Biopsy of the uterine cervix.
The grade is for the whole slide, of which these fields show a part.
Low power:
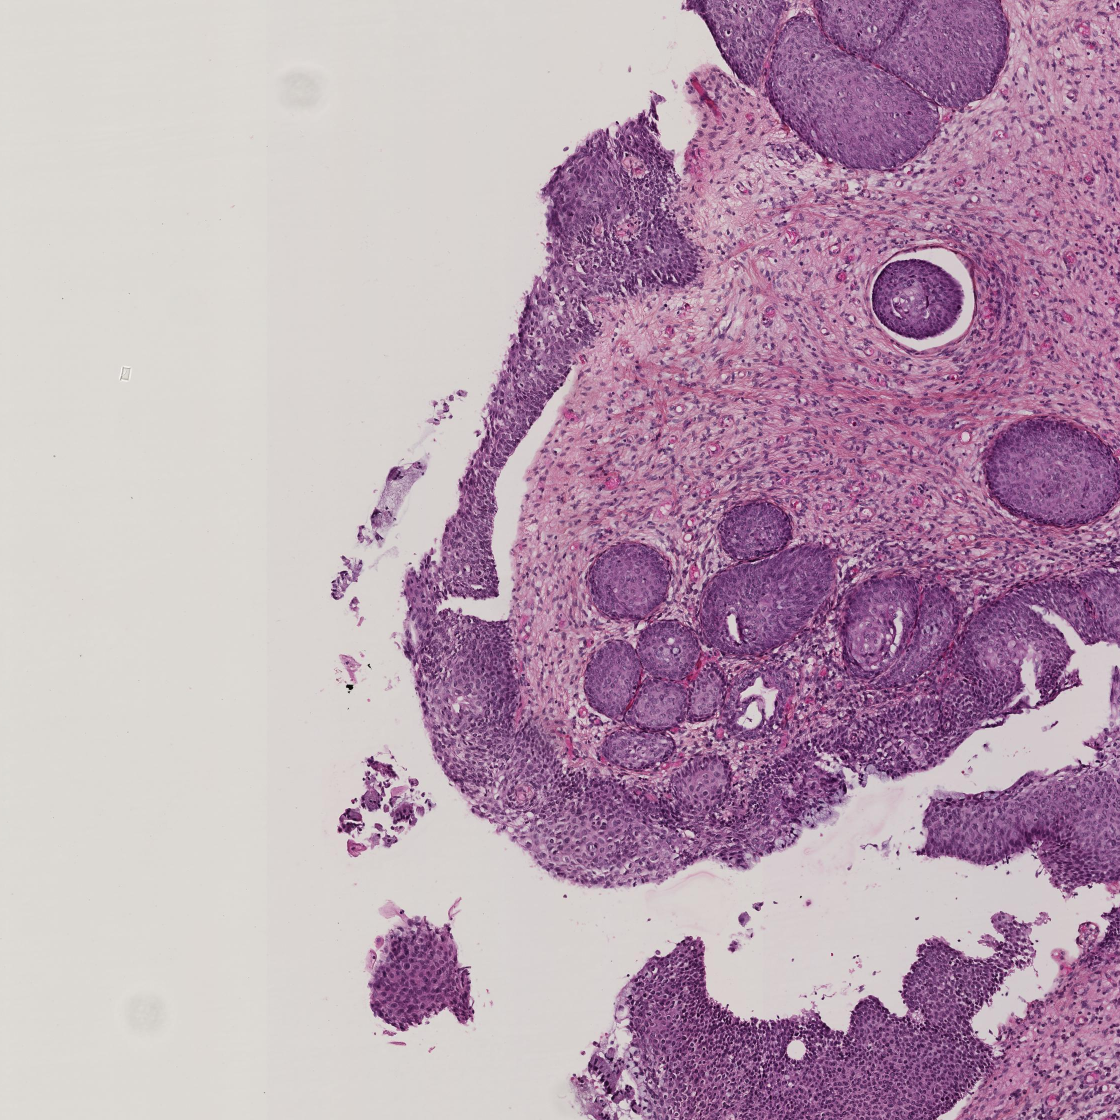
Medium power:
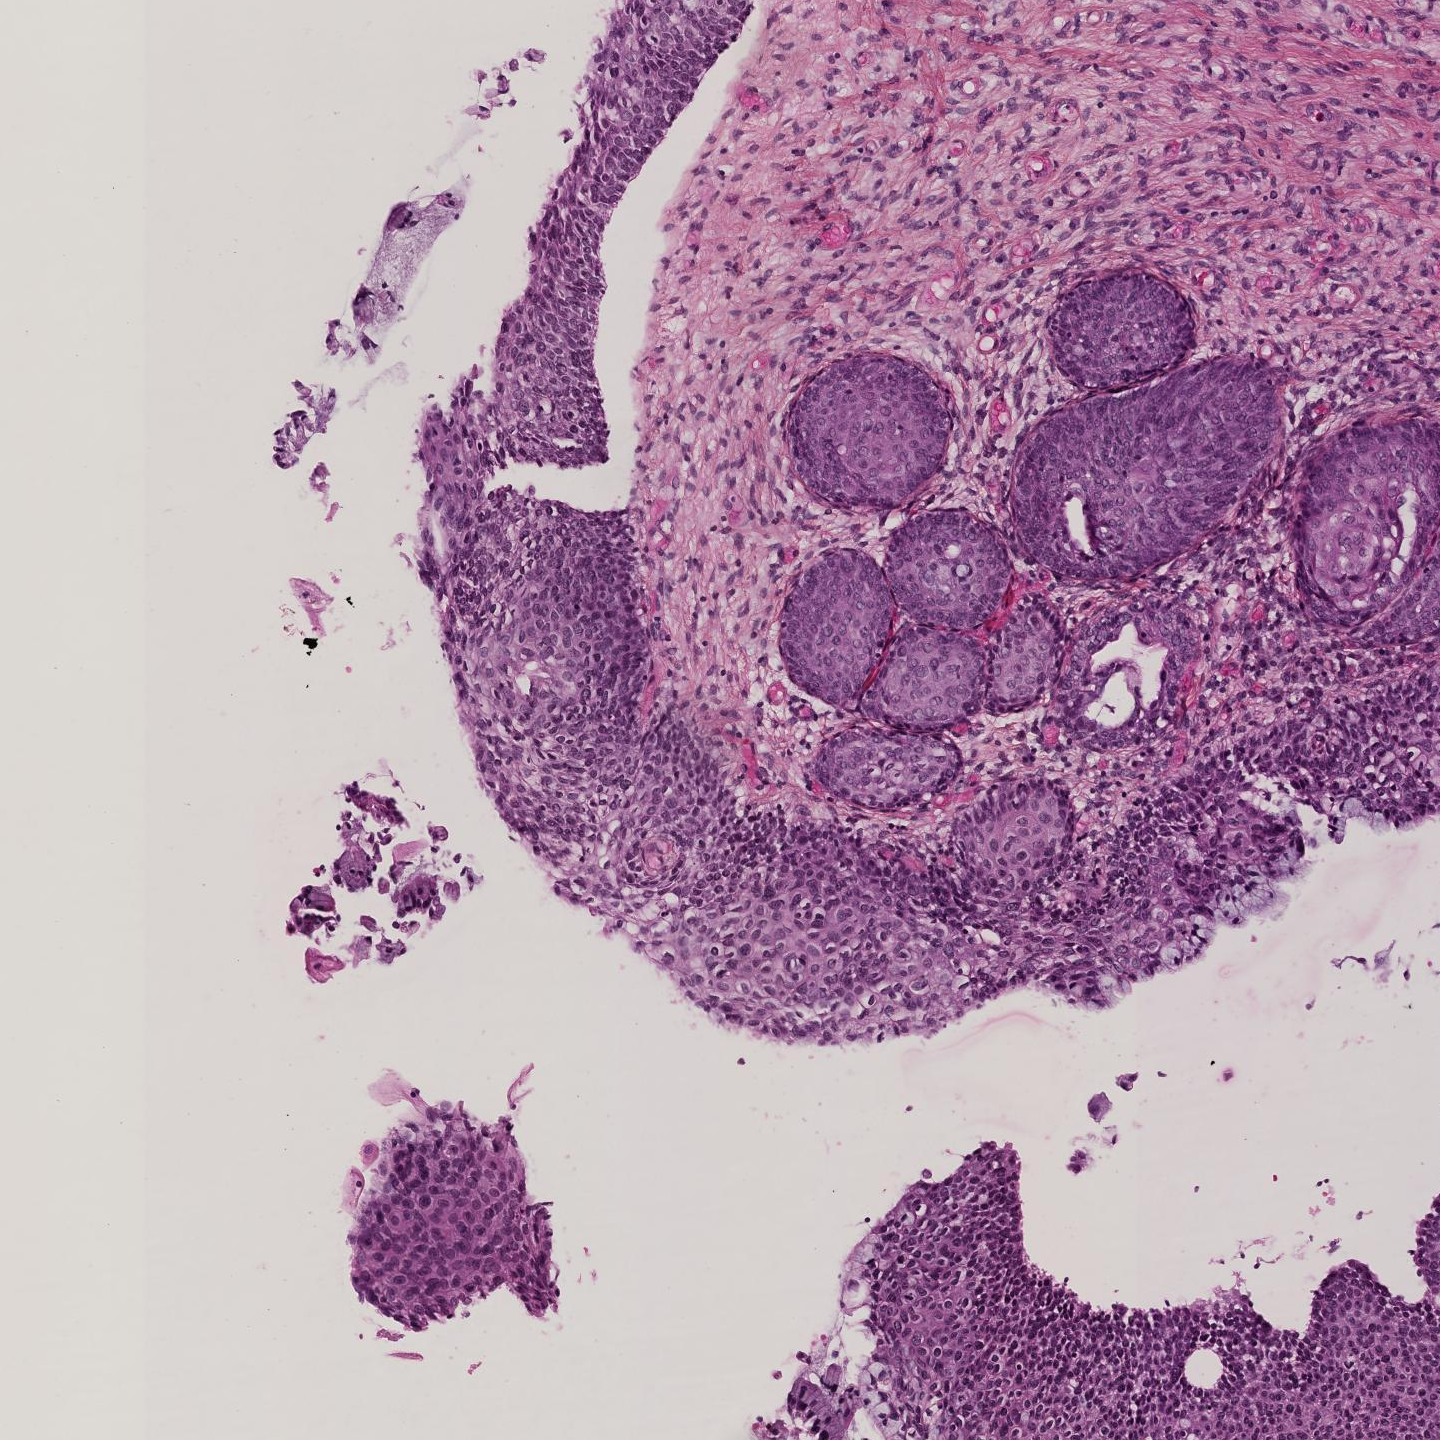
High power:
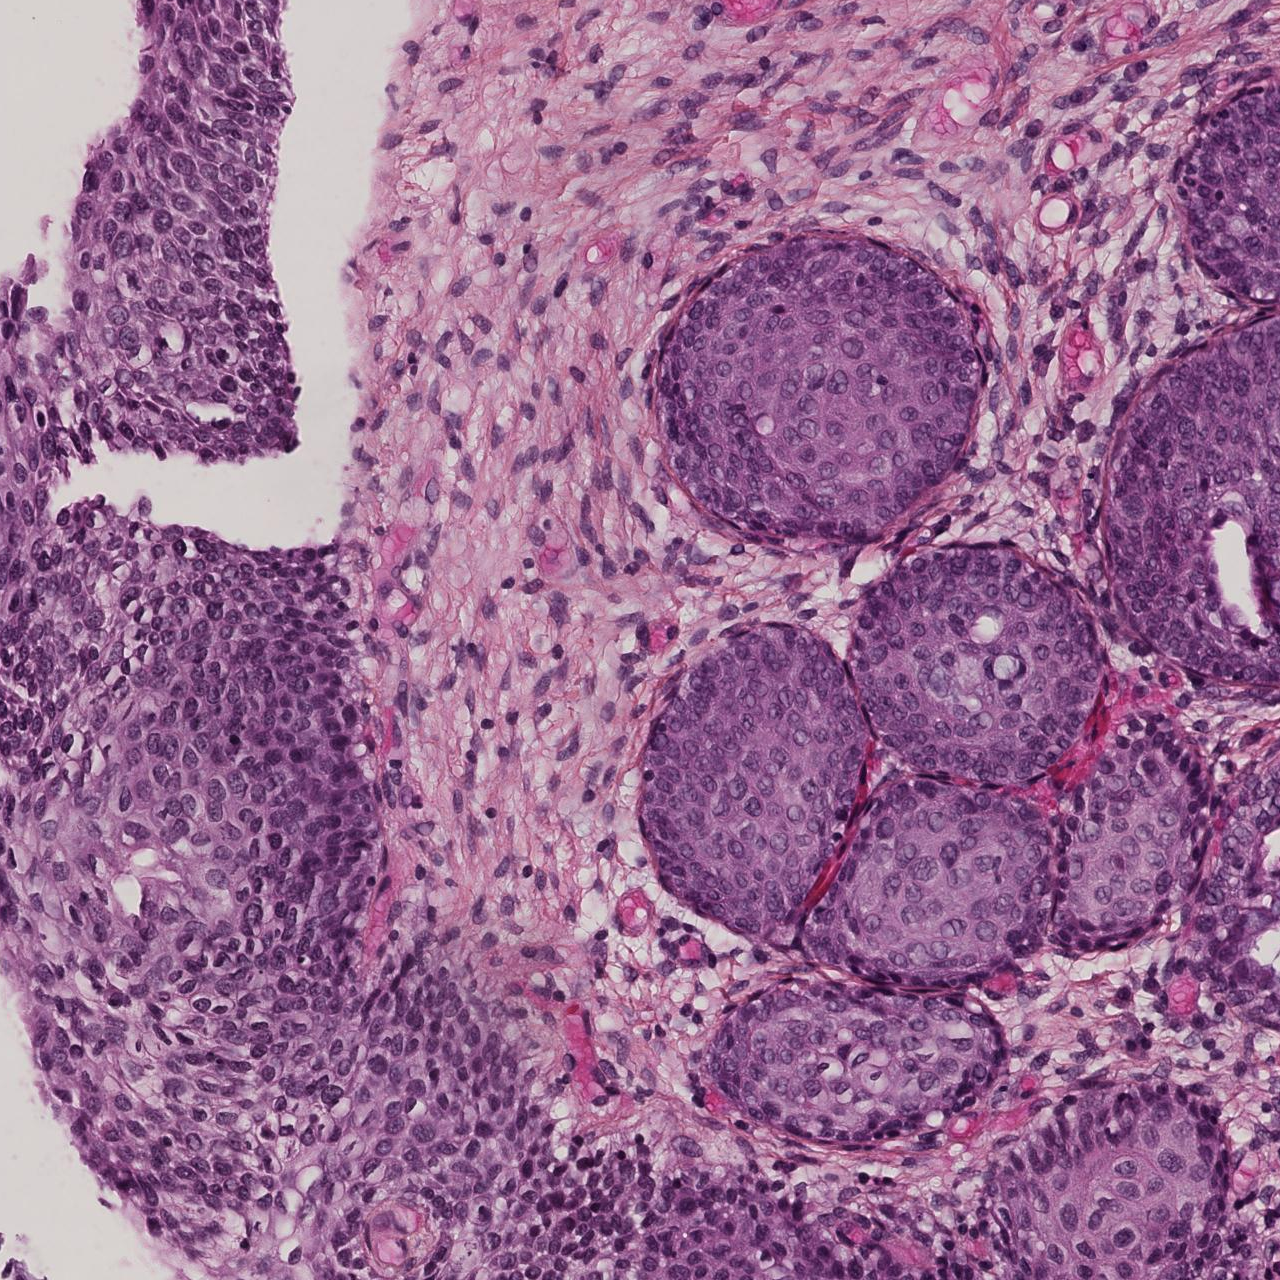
Most severe finding on the slide: HSIL (high-grade squamous intraepithelial lesion).